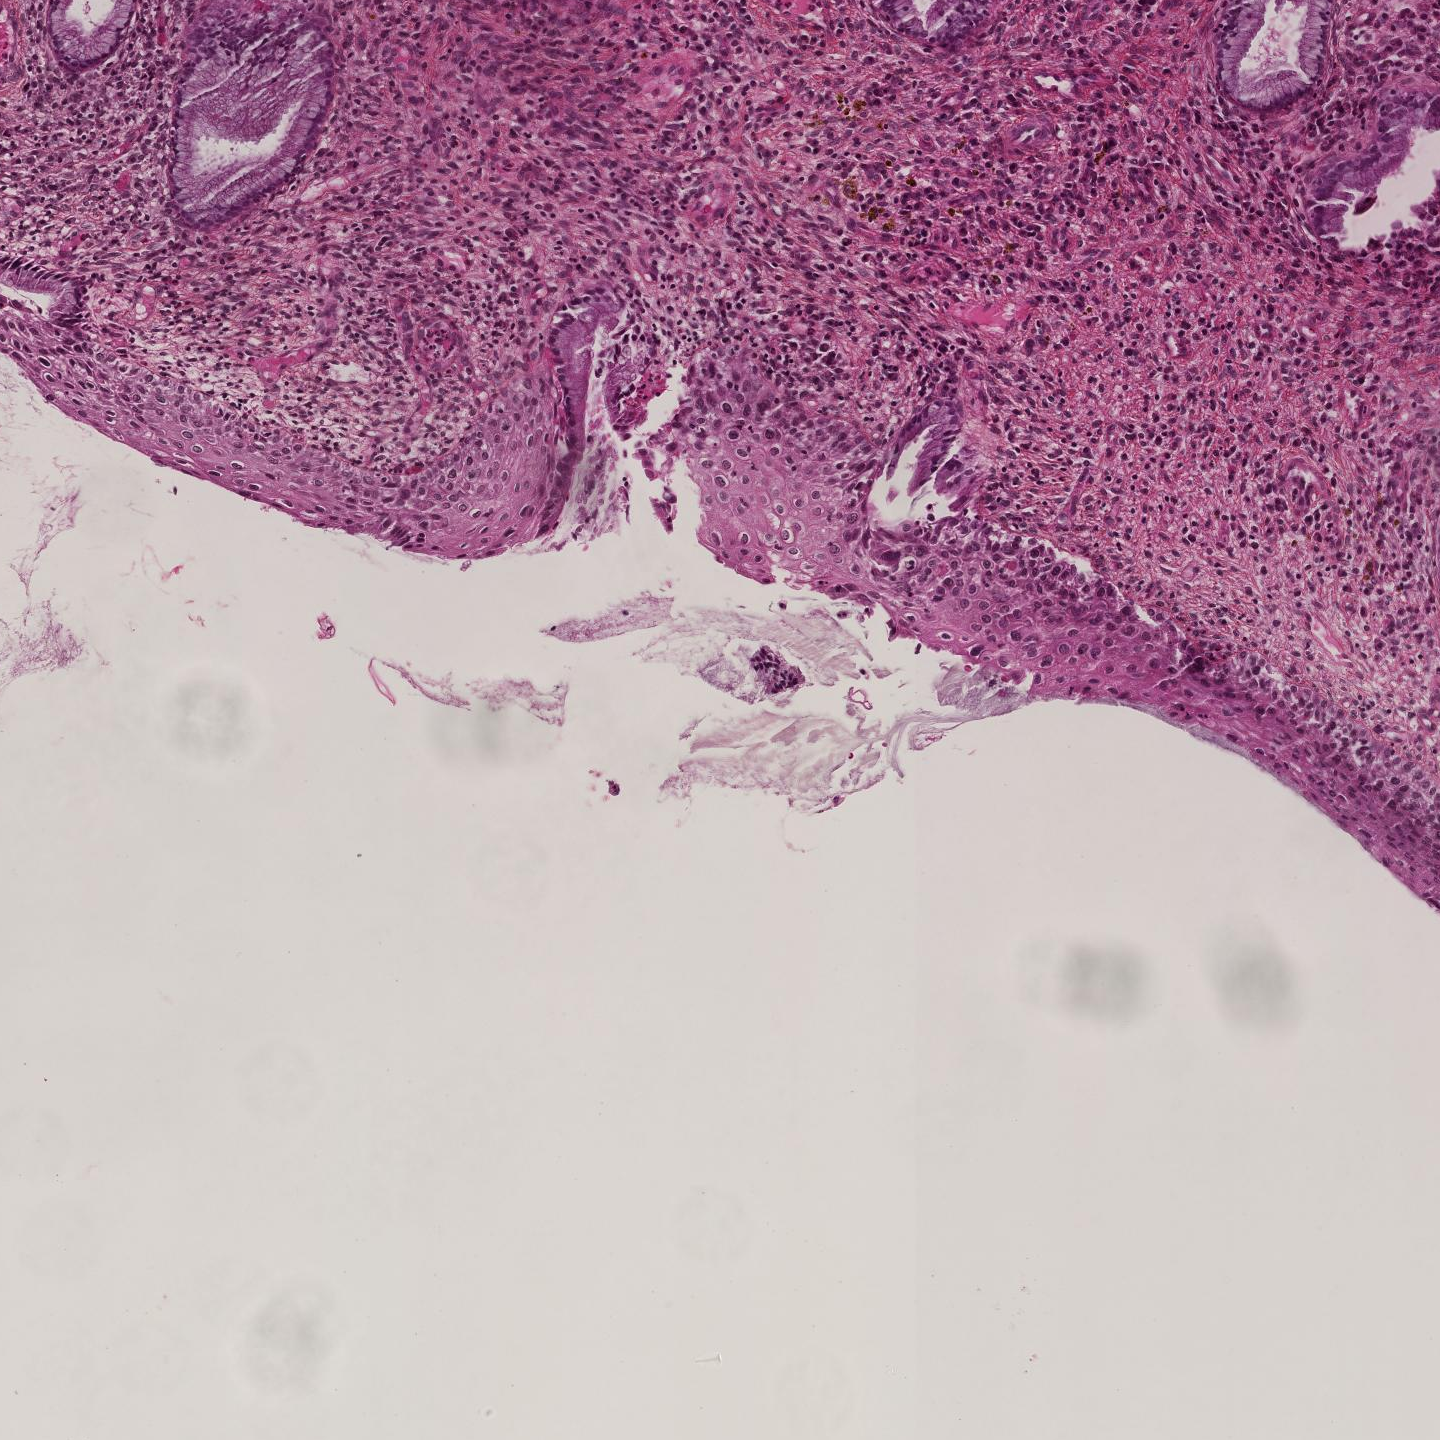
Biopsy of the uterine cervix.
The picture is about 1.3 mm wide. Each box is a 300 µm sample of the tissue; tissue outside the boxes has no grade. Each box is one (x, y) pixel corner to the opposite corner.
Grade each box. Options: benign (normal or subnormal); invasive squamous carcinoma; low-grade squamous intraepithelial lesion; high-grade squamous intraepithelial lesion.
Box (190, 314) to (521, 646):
Low-grade squamous intraepithelial lesion.
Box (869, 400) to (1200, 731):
Low-grade squamous intraepithelial lesion.